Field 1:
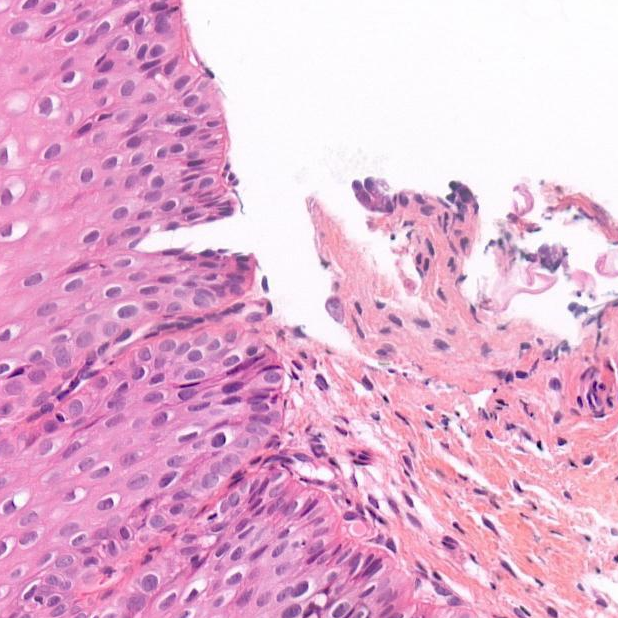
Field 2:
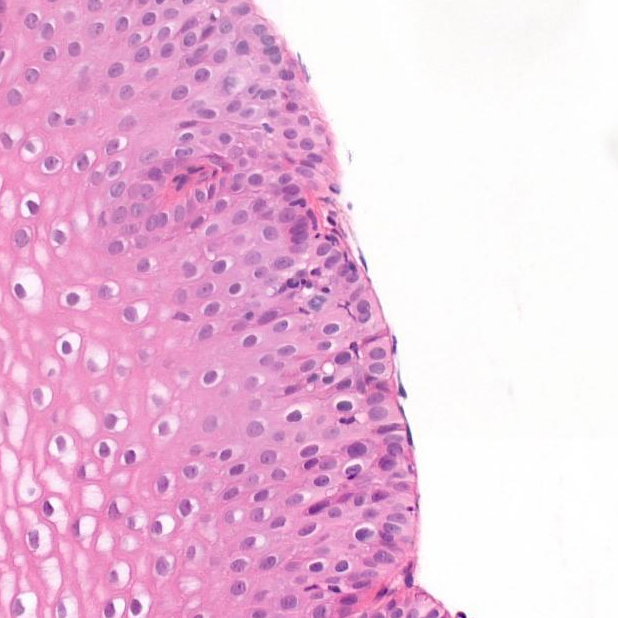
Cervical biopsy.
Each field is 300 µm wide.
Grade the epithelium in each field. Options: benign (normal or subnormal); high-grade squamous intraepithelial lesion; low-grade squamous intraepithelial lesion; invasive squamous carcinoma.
Field 1: benign (normal or subnormal).
Field 2: benign (normal or subnormal).